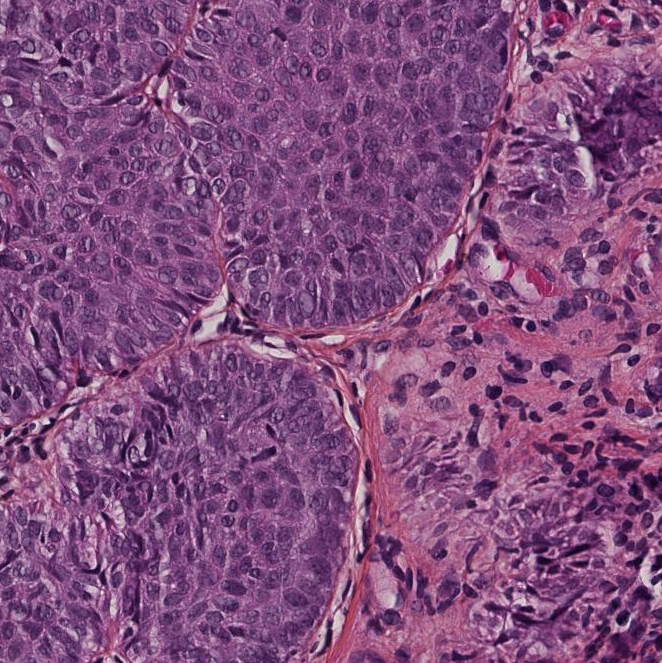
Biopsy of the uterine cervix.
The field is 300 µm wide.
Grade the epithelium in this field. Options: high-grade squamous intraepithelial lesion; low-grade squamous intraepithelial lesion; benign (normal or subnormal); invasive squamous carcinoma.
High-grade squamous intraepithelial lesion.